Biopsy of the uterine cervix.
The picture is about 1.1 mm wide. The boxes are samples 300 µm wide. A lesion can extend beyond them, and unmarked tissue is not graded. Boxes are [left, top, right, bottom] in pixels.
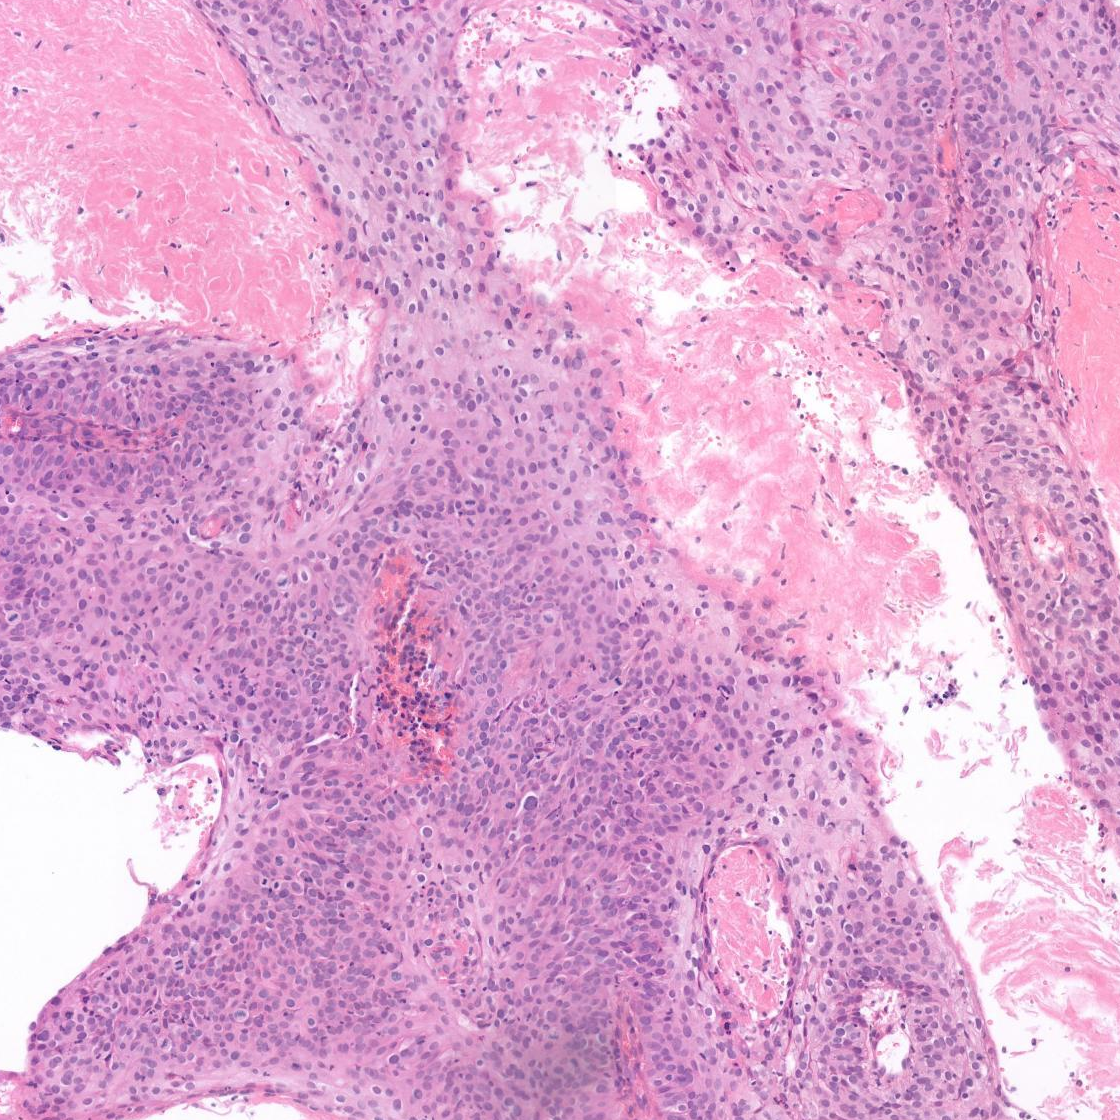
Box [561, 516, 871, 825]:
Invasive cancer (squamous carcinoma).